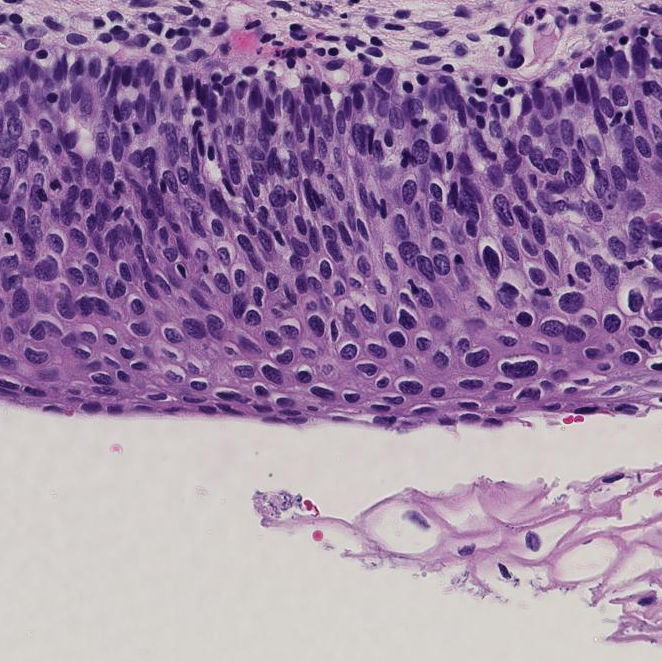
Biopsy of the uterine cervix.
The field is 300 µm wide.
HSIL (high-grade squamous intraepithelial lesion).